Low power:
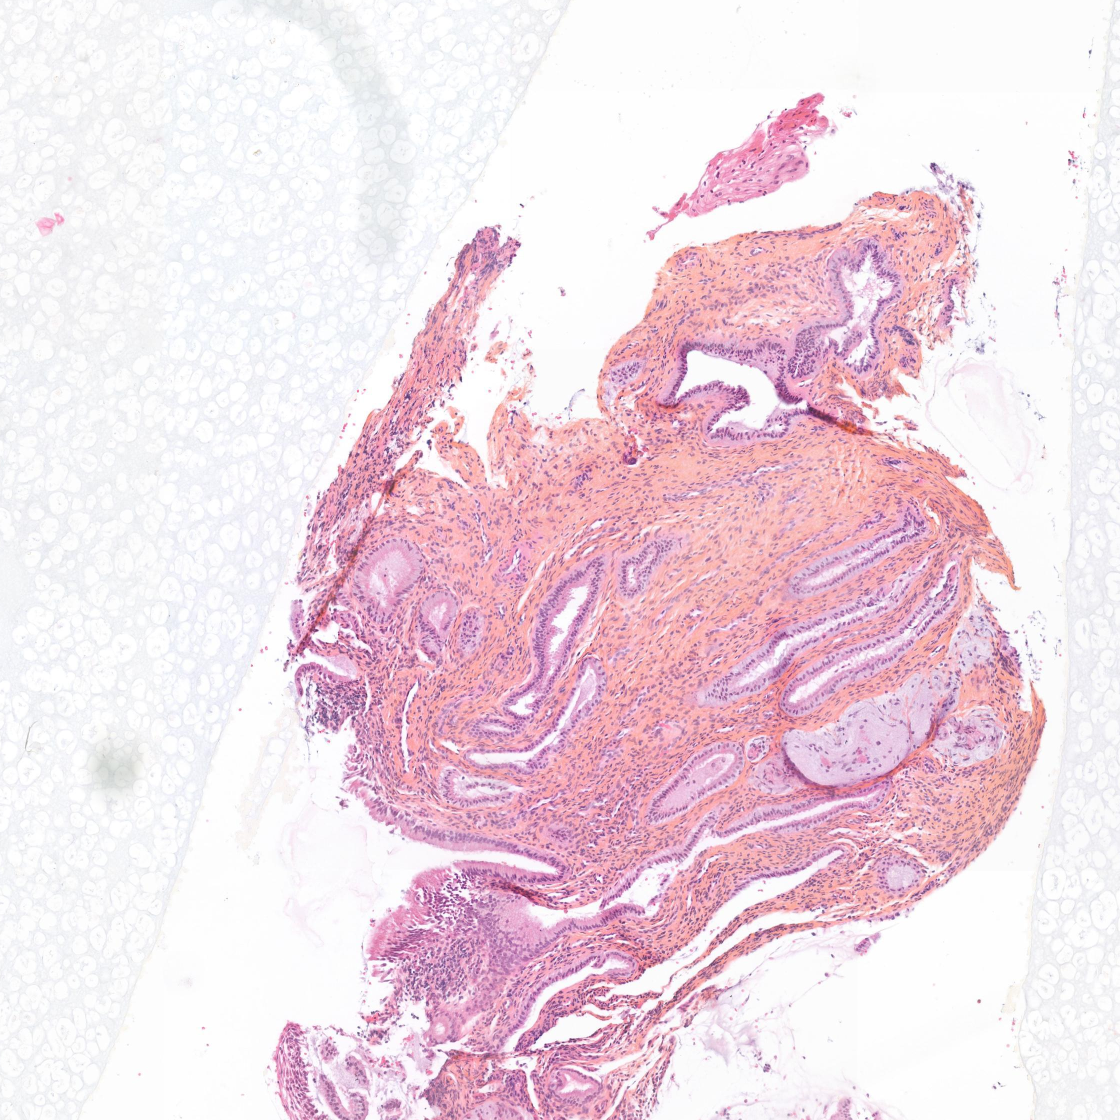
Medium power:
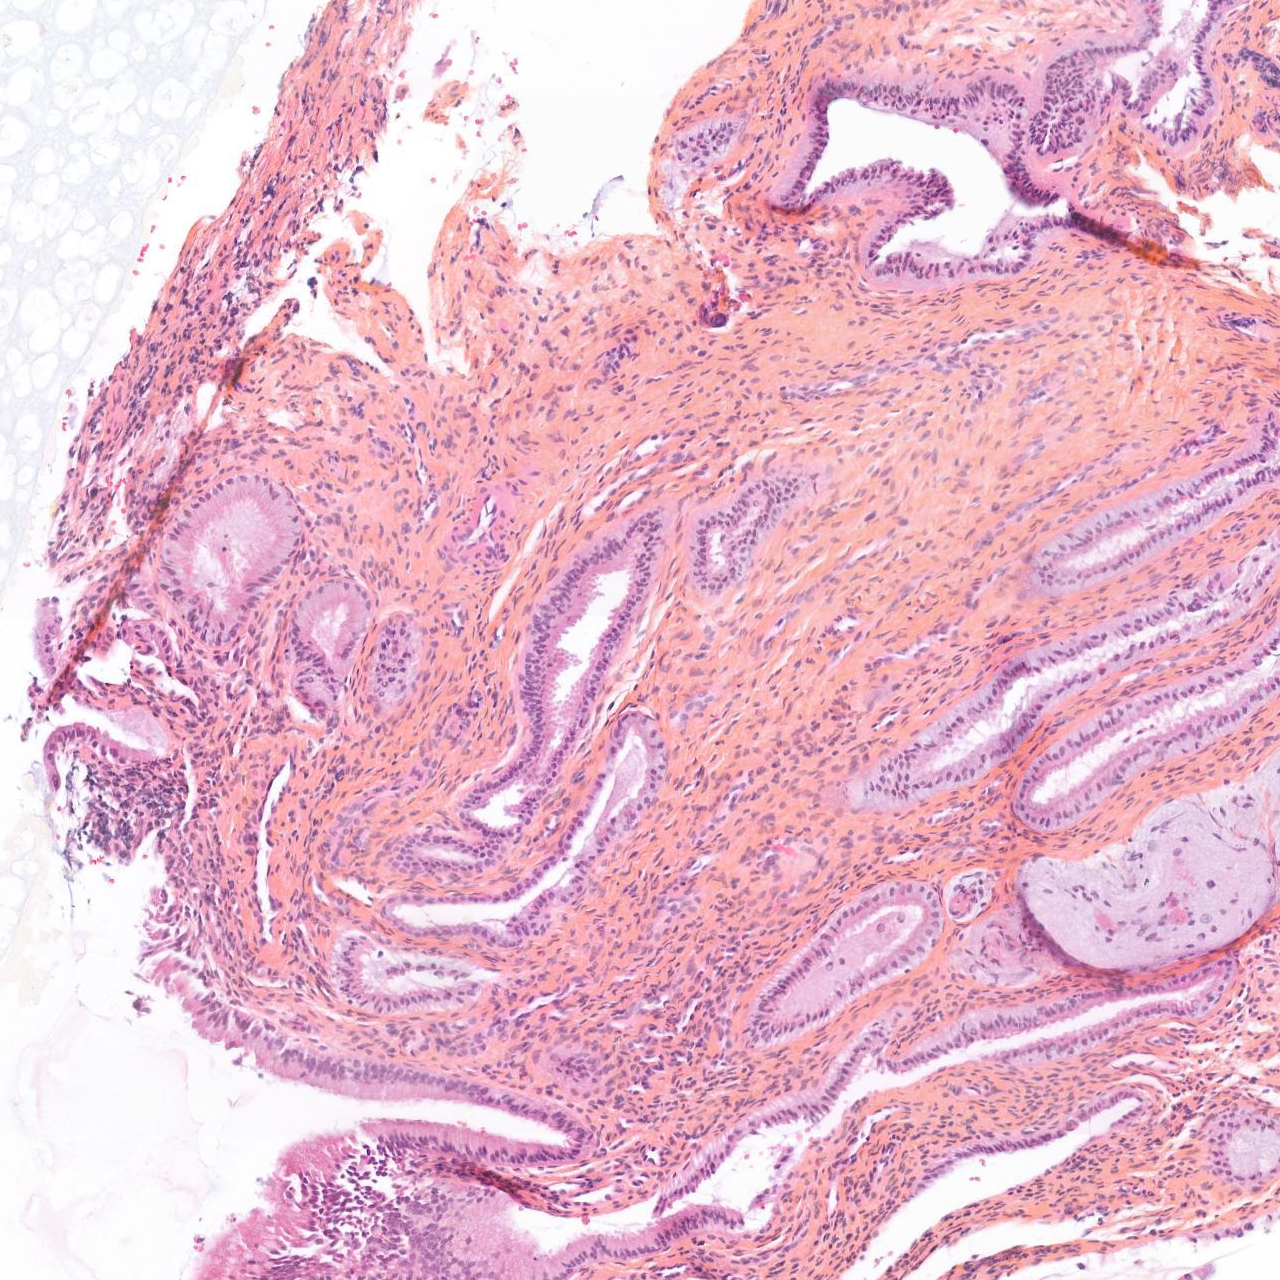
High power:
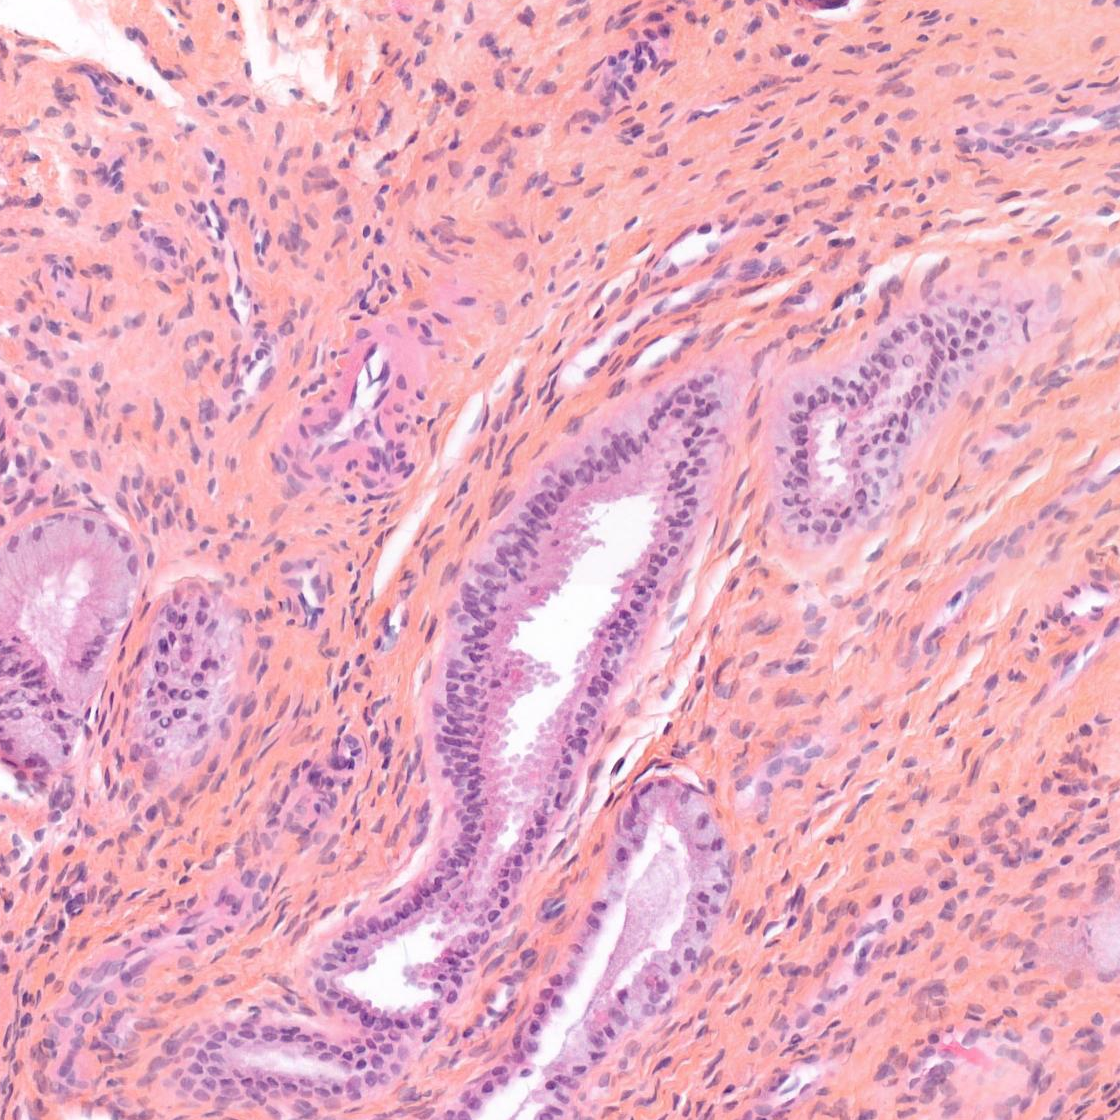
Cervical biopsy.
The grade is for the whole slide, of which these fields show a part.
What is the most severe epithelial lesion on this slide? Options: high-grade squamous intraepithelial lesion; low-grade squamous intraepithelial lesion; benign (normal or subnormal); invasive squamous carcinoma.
Benign (normal or subnormal).